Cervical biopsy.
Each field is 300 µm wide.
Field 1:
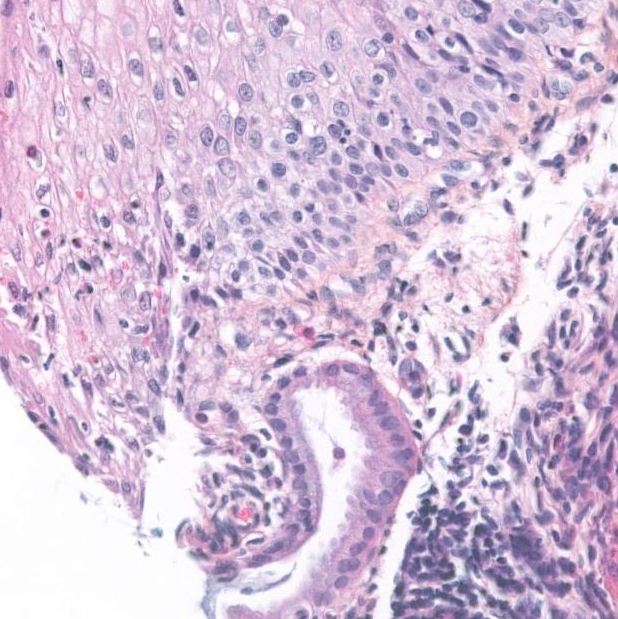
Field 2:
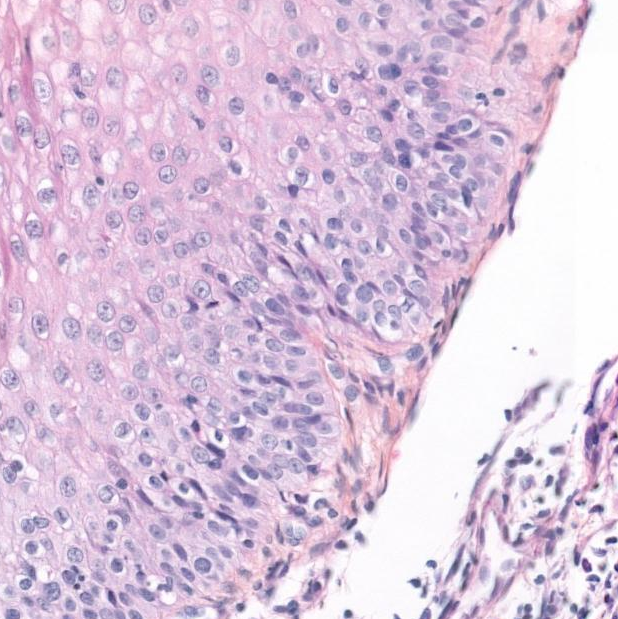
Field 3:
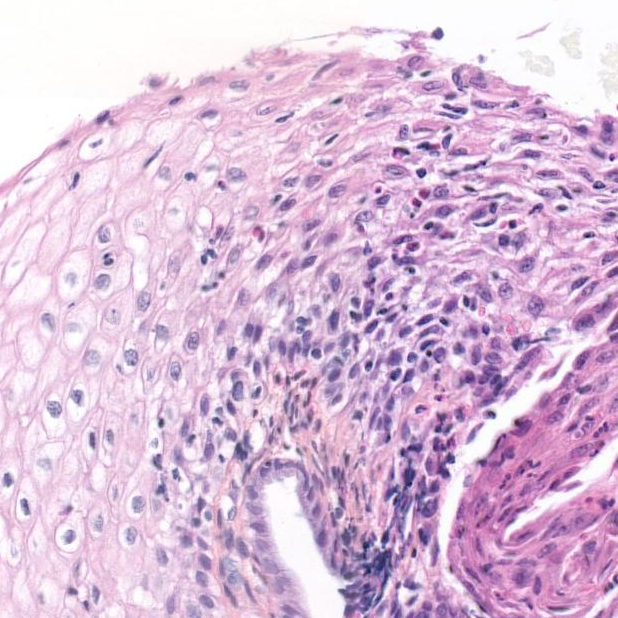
Field 1: LSIL (low-grade squamous intraepithelial lesion).
Field 2: LSIL (low-grade squamous intraepithelial lesion).
Field 3: LSIL (low-grade squamous intraepithelial lesion).